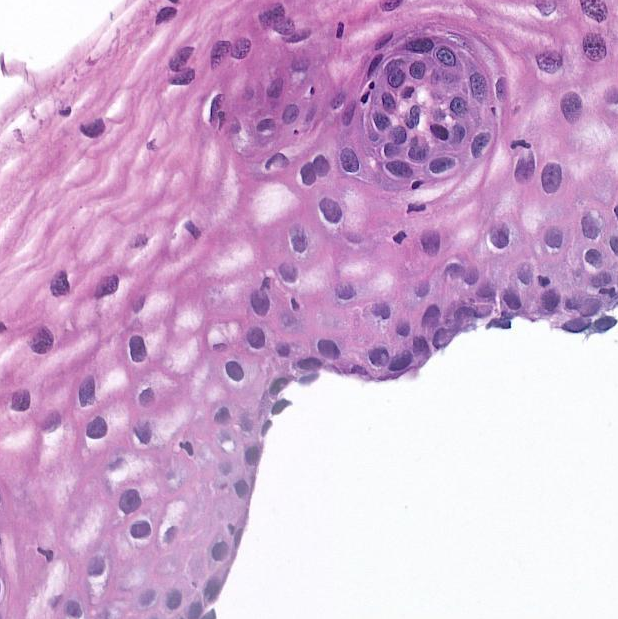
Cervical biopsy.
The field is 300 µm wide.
Benign (normal or subnormal).